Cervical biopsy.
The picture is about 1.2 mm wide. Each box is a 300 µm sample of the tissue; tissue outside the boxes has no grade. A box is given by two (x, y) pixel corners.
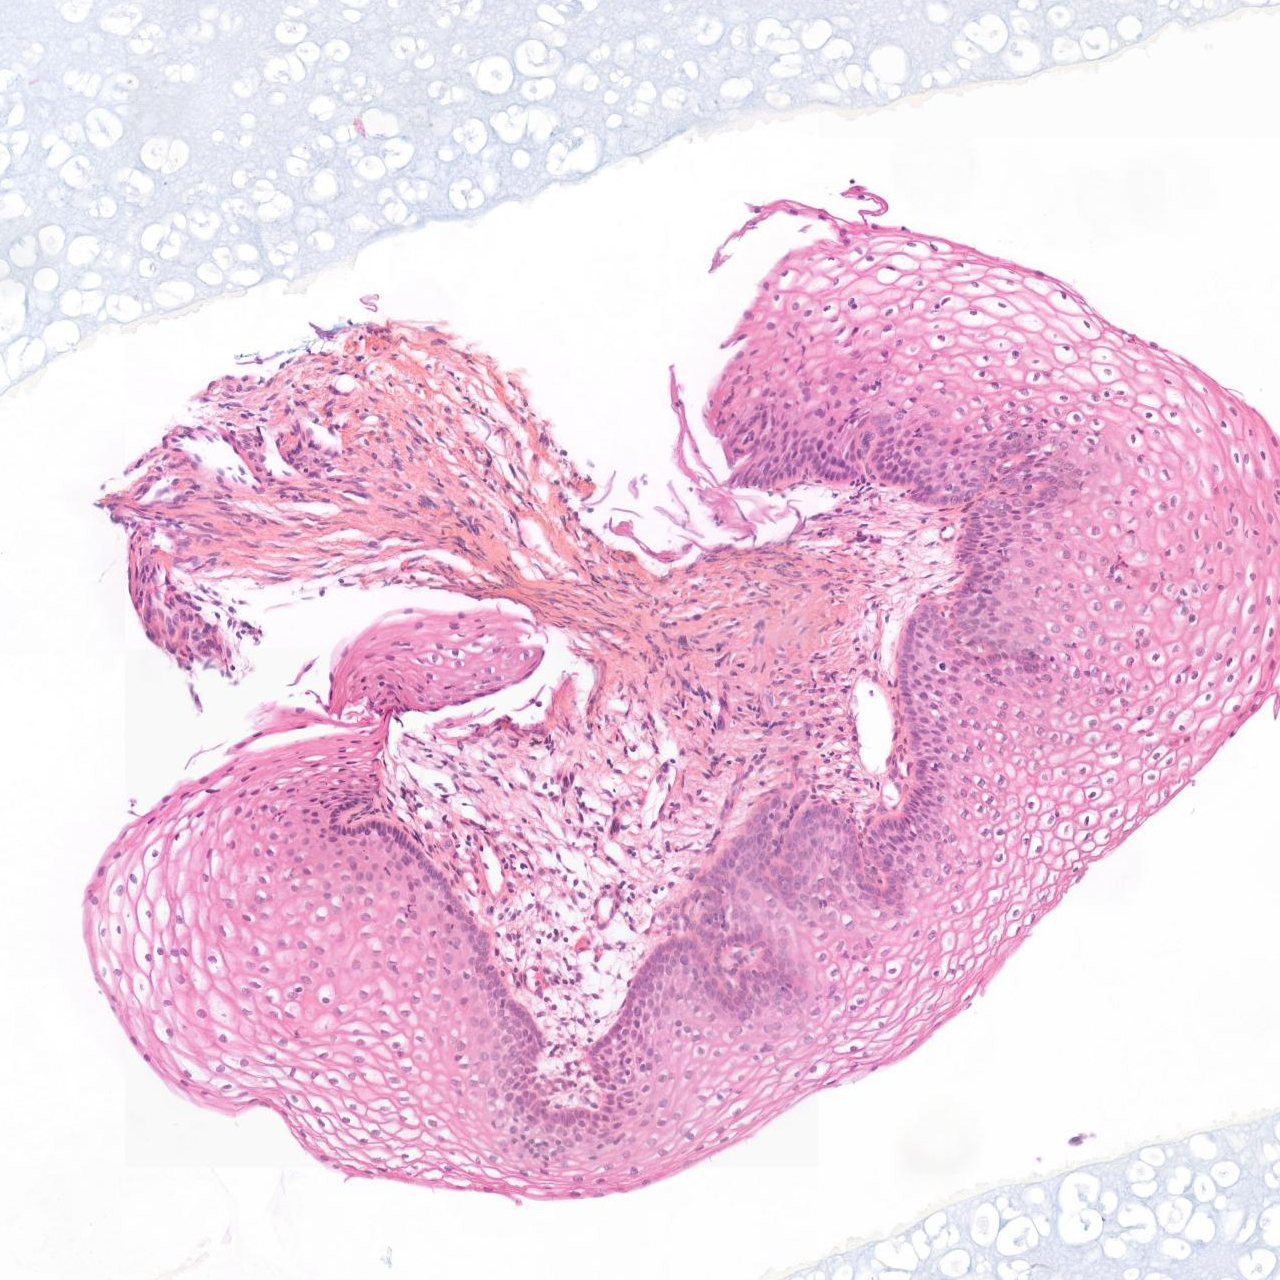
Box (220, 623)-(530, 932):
Benign (normal or subnormal).
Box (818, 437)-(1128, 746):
Benign (normal or subnormal).
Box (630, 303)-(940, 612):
Benign (normal or subnormal).
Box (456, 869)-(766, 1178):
Benign (normal or subnormal).
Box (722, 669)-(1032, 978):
Benign (normal or subnormal).